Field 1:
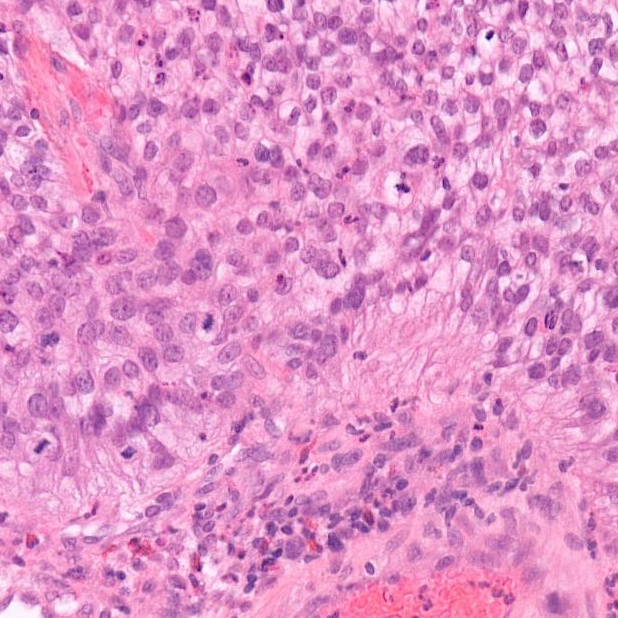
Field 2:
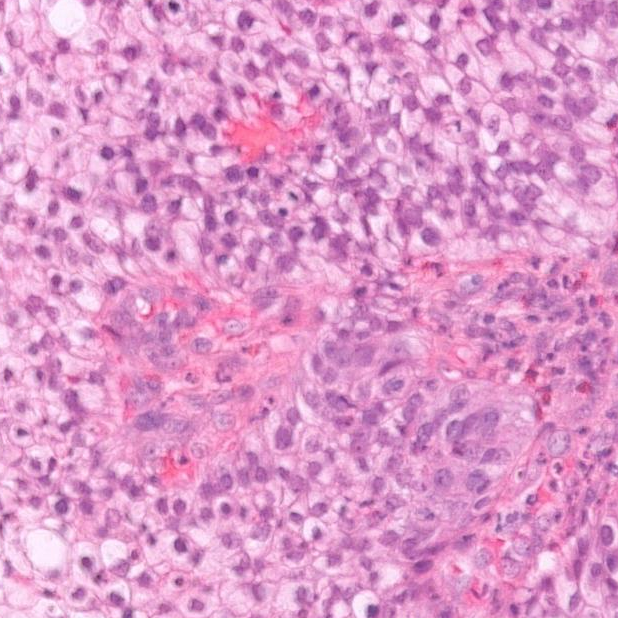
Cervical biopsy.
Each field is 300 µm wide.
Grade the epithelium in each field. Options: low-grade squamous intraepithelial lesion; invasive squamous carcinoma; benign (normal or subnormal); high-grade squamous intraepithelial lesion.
Field 1: invasive squamous carcinoma.
Field 2: invasive squamous carcinoma.